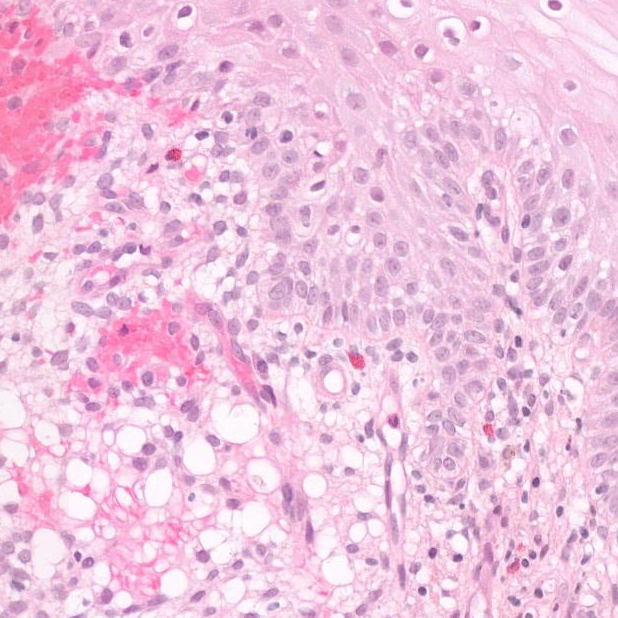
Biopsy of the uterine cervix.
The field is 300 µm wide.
Benign.